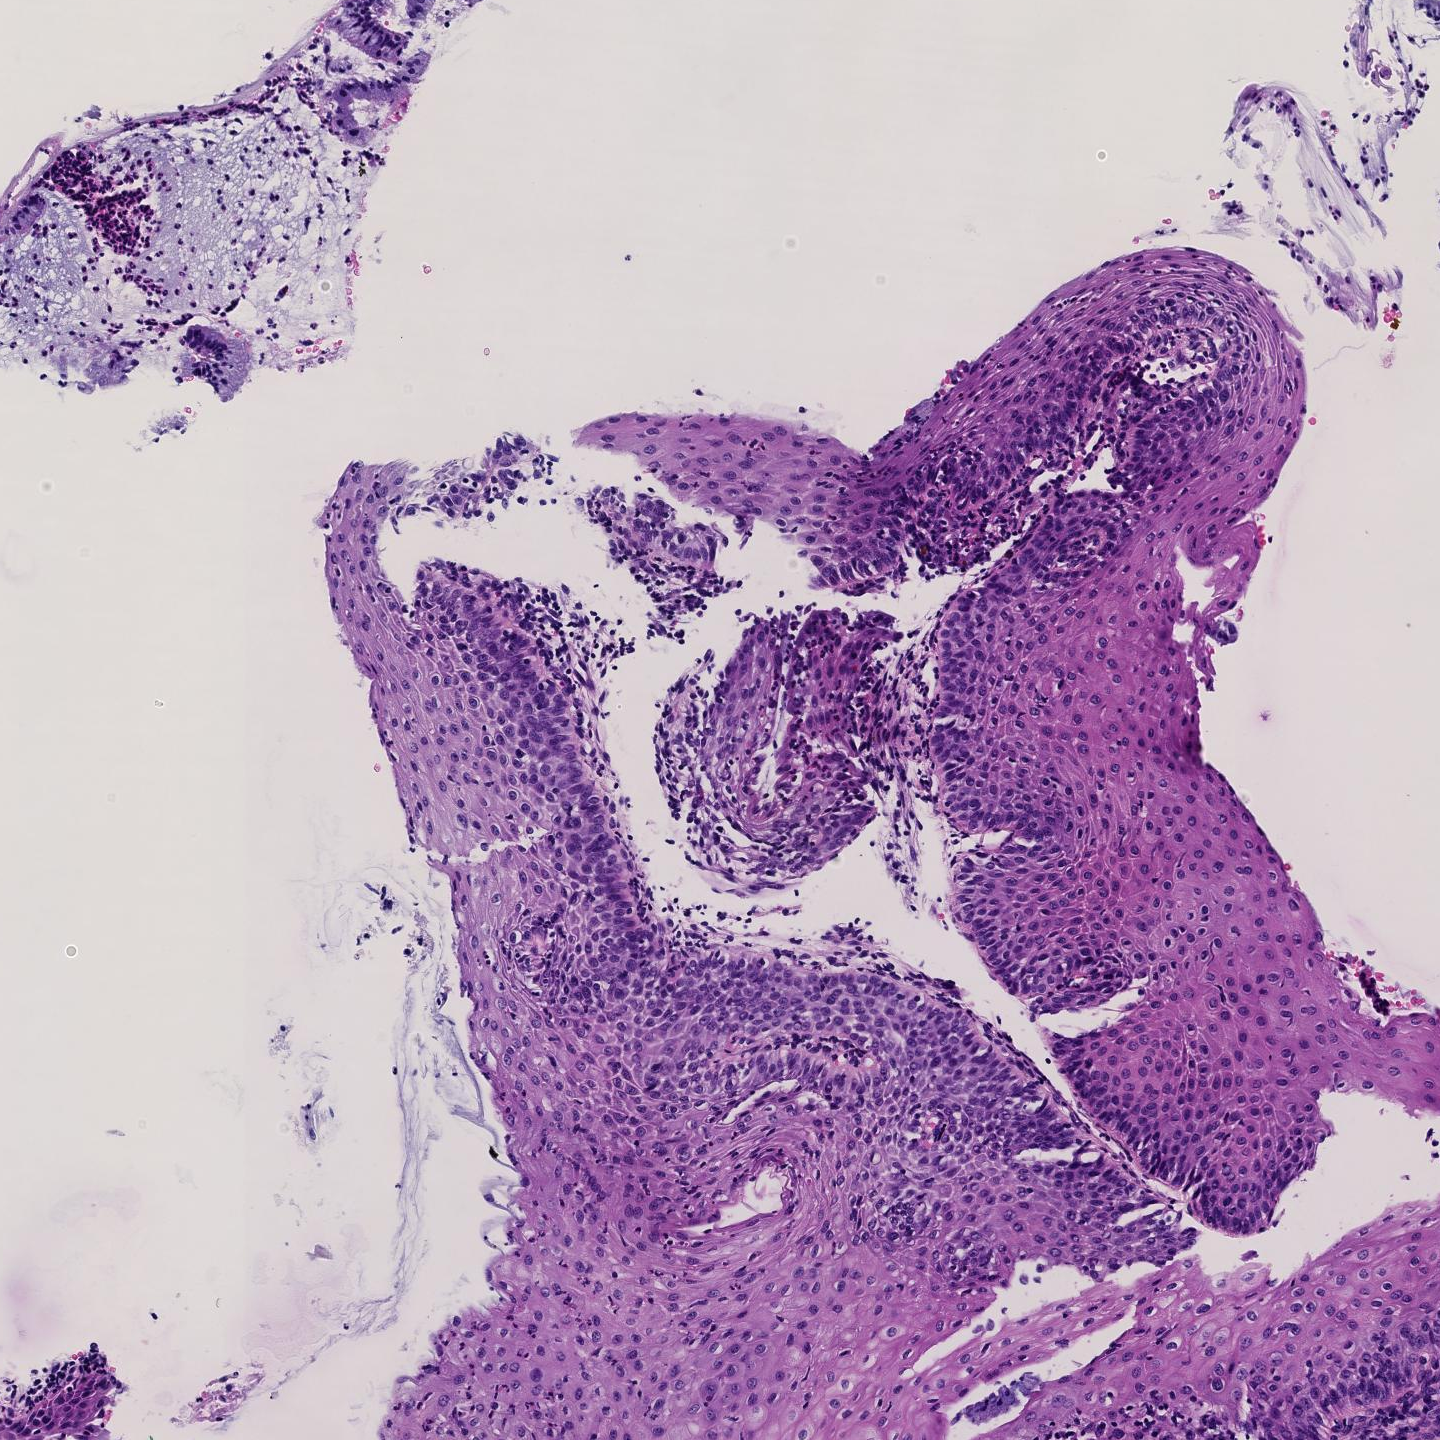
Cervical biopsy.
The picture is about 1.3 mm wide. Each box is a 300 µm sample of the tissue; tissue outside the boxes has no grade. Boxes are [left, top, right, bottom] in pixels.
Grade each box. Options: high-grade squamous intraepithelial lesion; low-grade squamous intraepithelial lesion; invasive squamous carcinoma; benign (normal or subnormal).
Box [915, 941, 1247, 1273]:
Benign (normal or subnormal).
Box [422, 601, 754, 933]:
Benign (normal or subnormal).